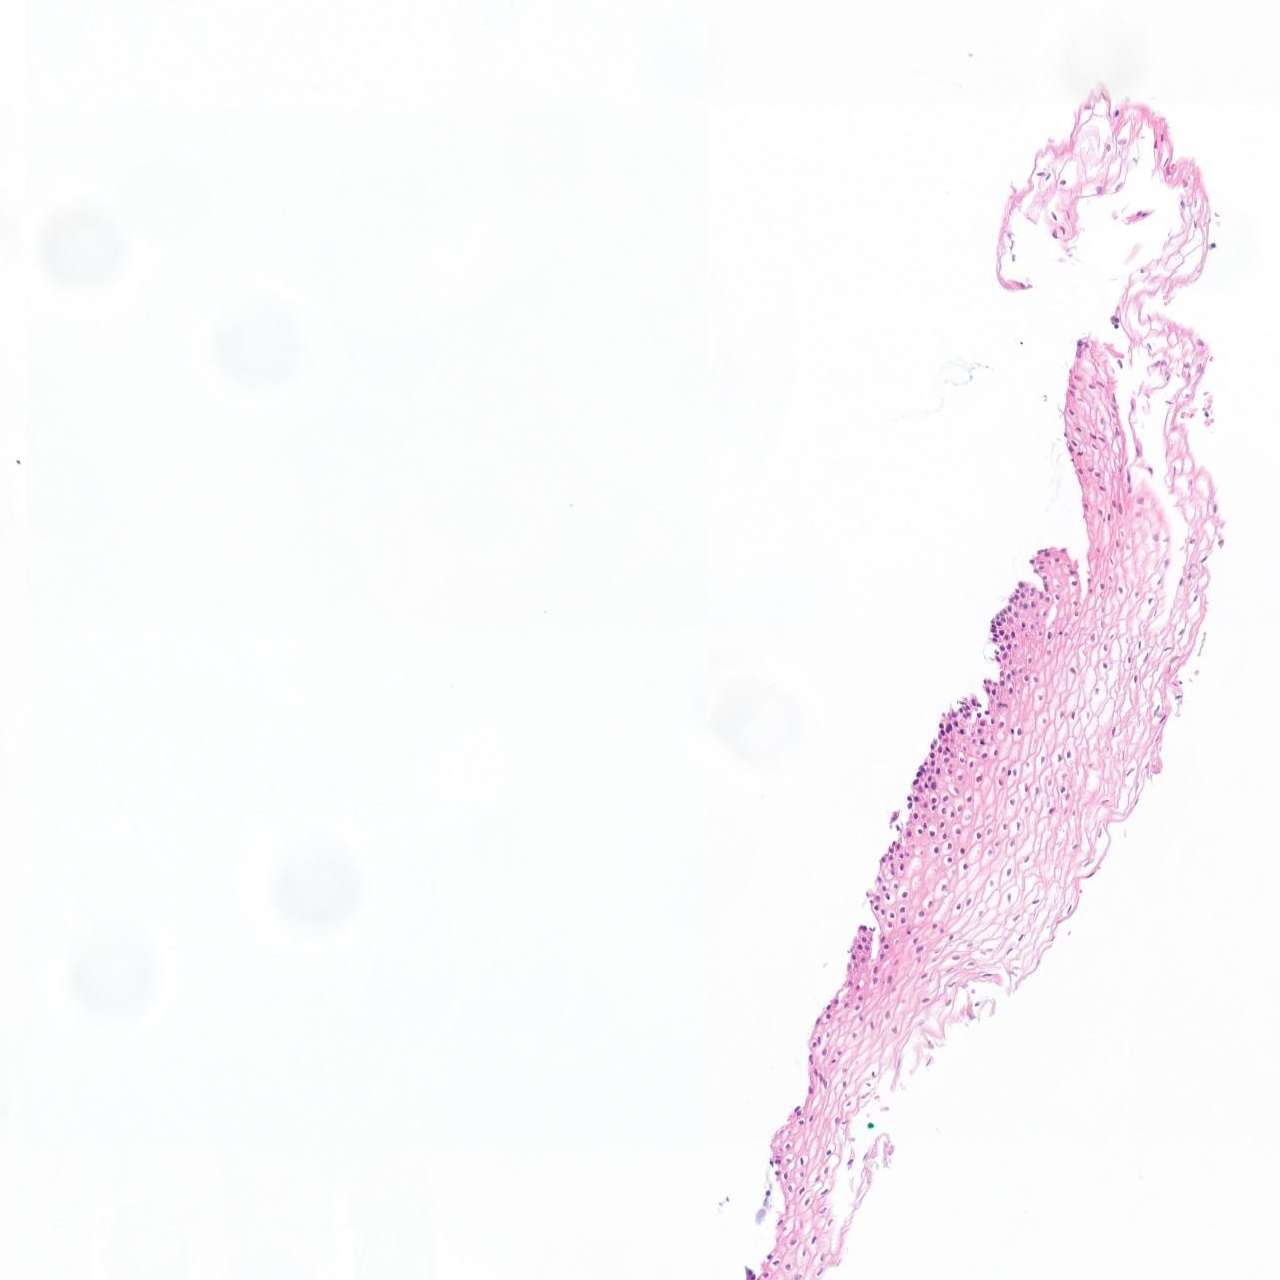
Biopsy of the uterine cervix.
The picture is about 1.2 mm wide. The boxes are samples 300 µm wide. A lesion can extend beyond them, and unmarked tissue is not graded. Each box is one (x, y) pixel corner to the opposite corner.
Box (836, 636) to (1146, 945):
Benign.